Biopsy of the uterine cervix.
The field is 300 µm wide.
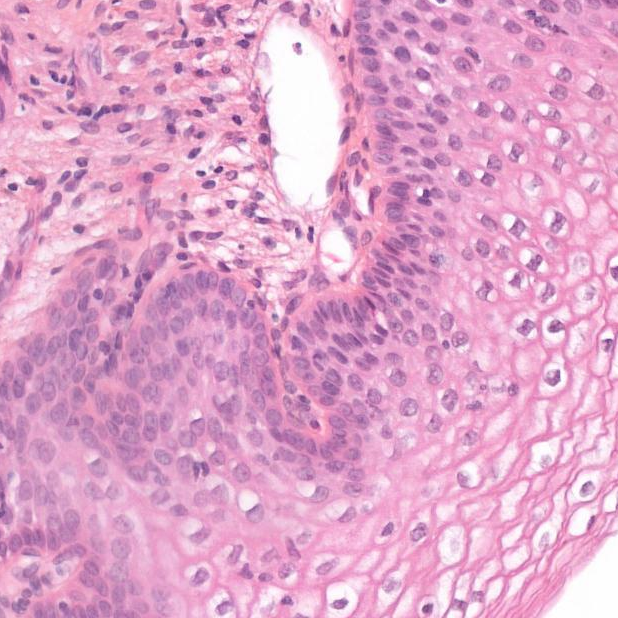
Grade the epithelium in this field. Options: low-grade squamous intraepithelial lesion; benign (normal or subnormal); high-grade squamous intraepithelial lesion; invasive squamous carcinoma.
Benign (normal or subnormal).